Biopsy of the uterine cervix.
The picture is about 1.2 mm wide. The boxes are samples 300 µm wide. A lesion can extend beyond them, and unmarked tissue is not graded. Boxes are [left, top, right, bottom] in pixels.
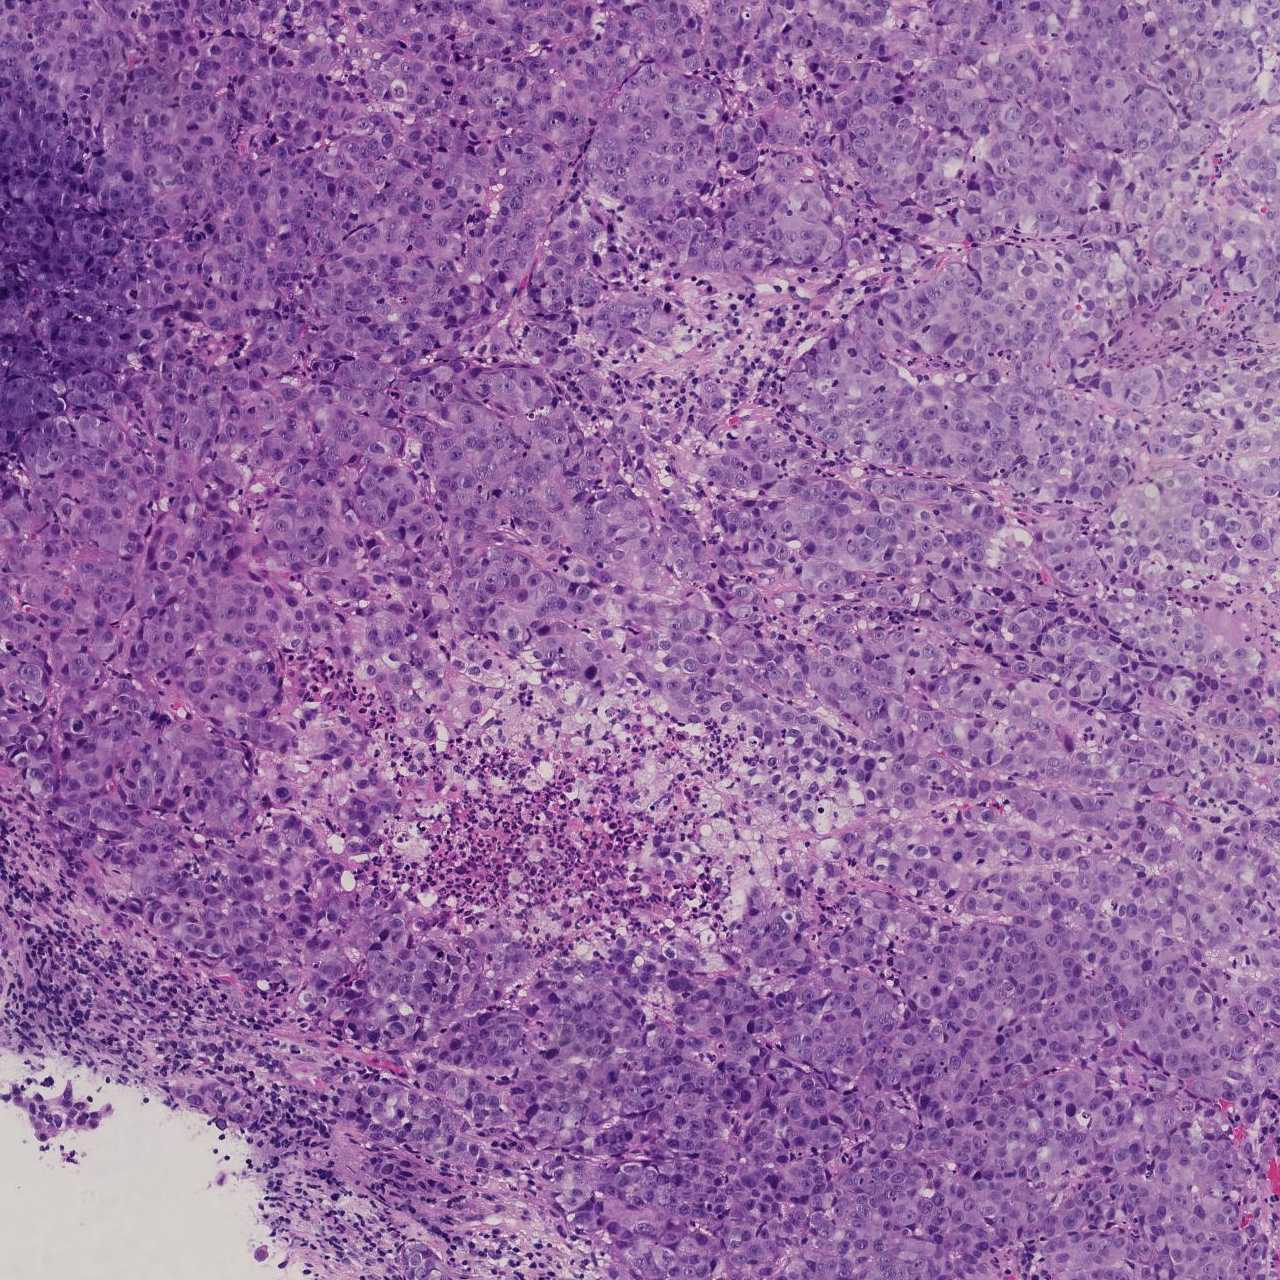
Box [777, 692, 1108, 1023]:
Invasive squamous carcinoma.